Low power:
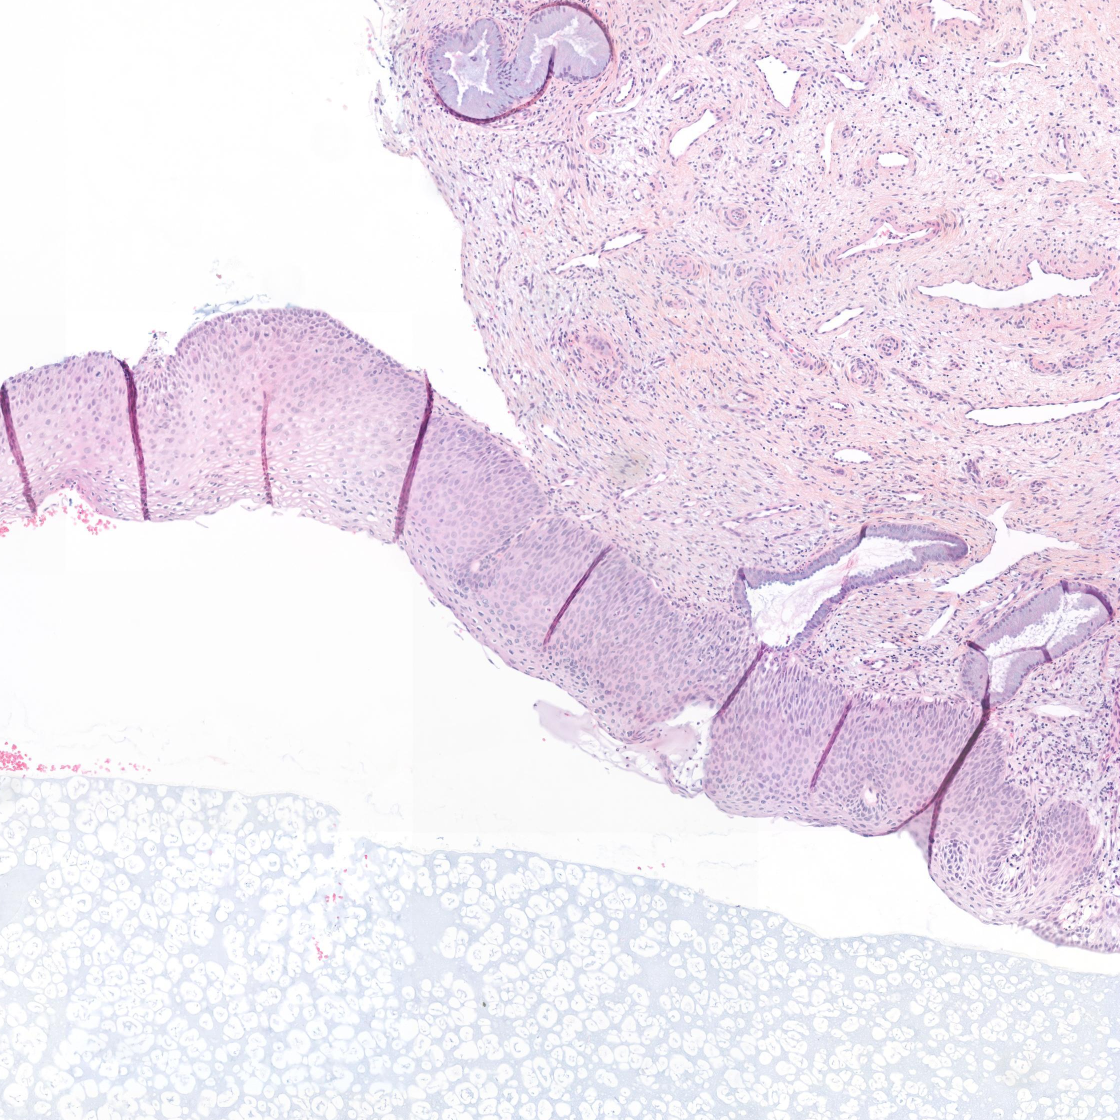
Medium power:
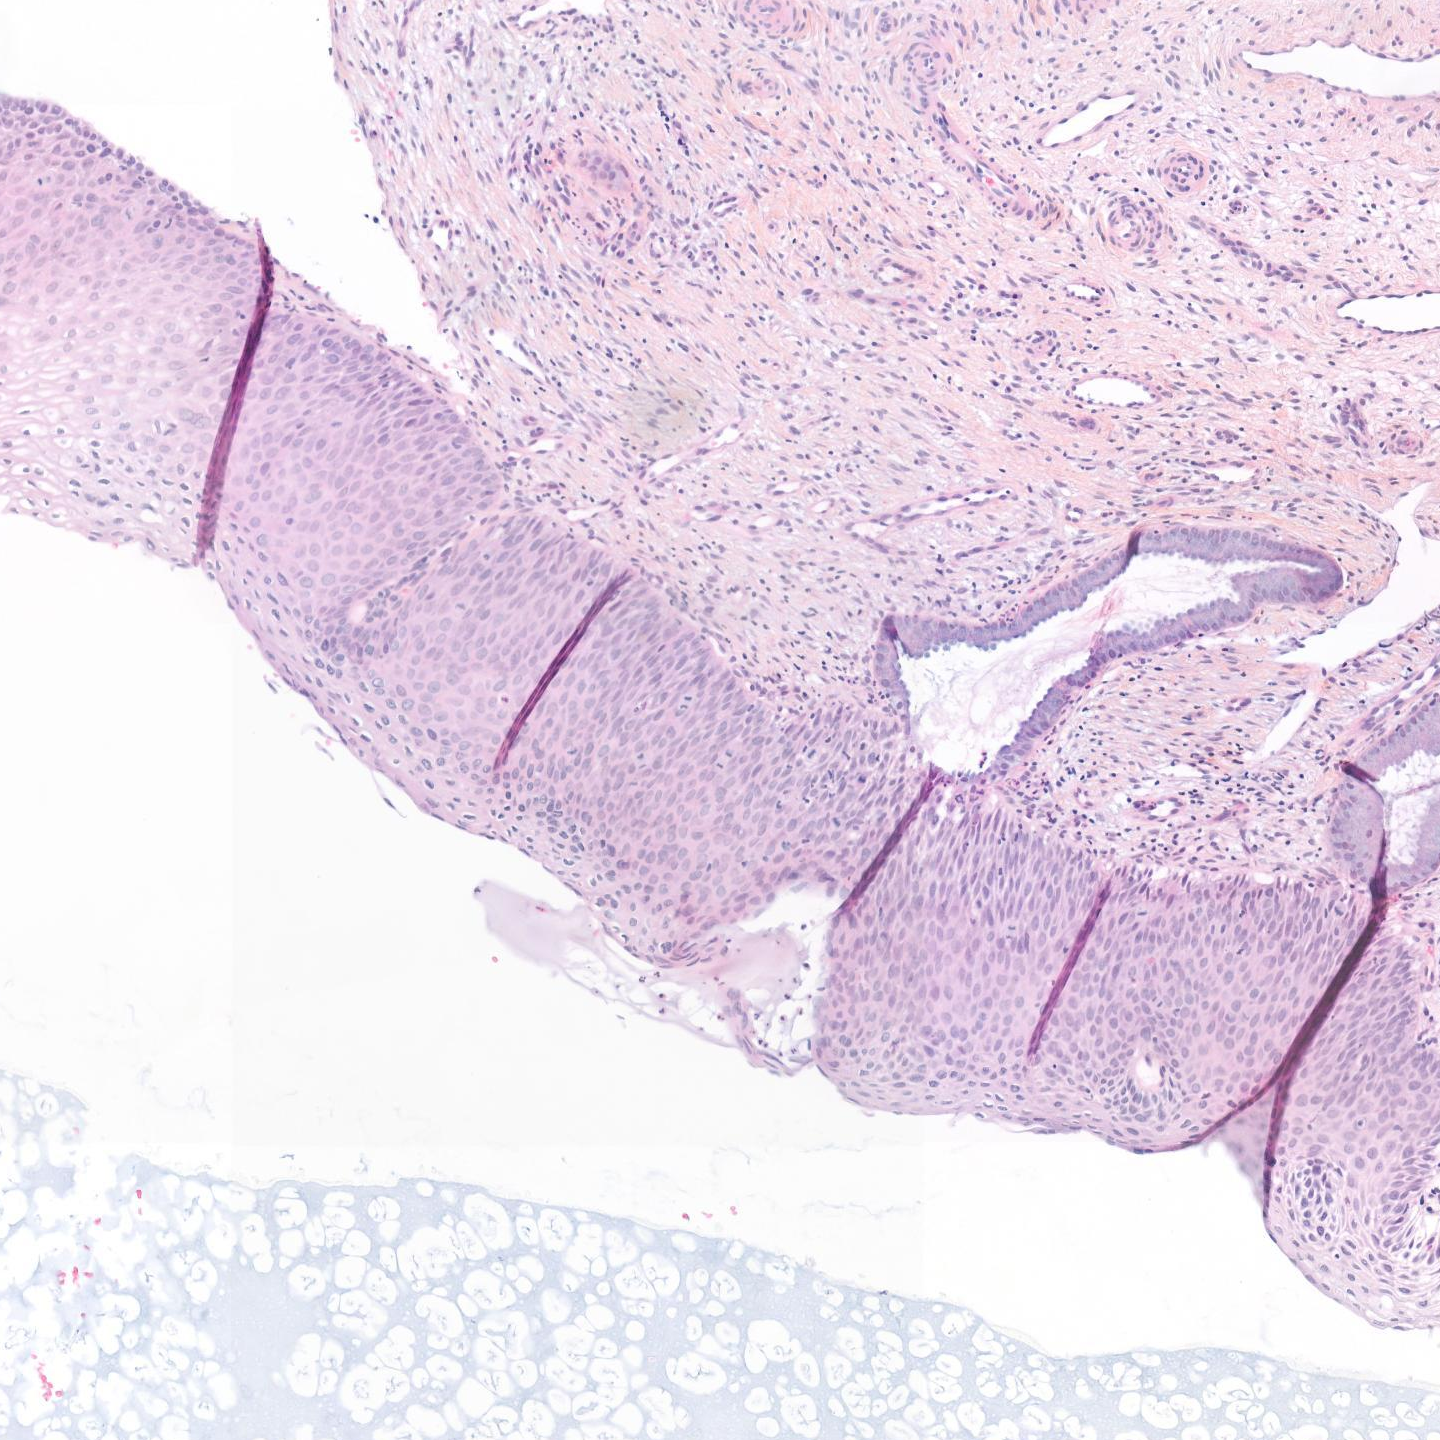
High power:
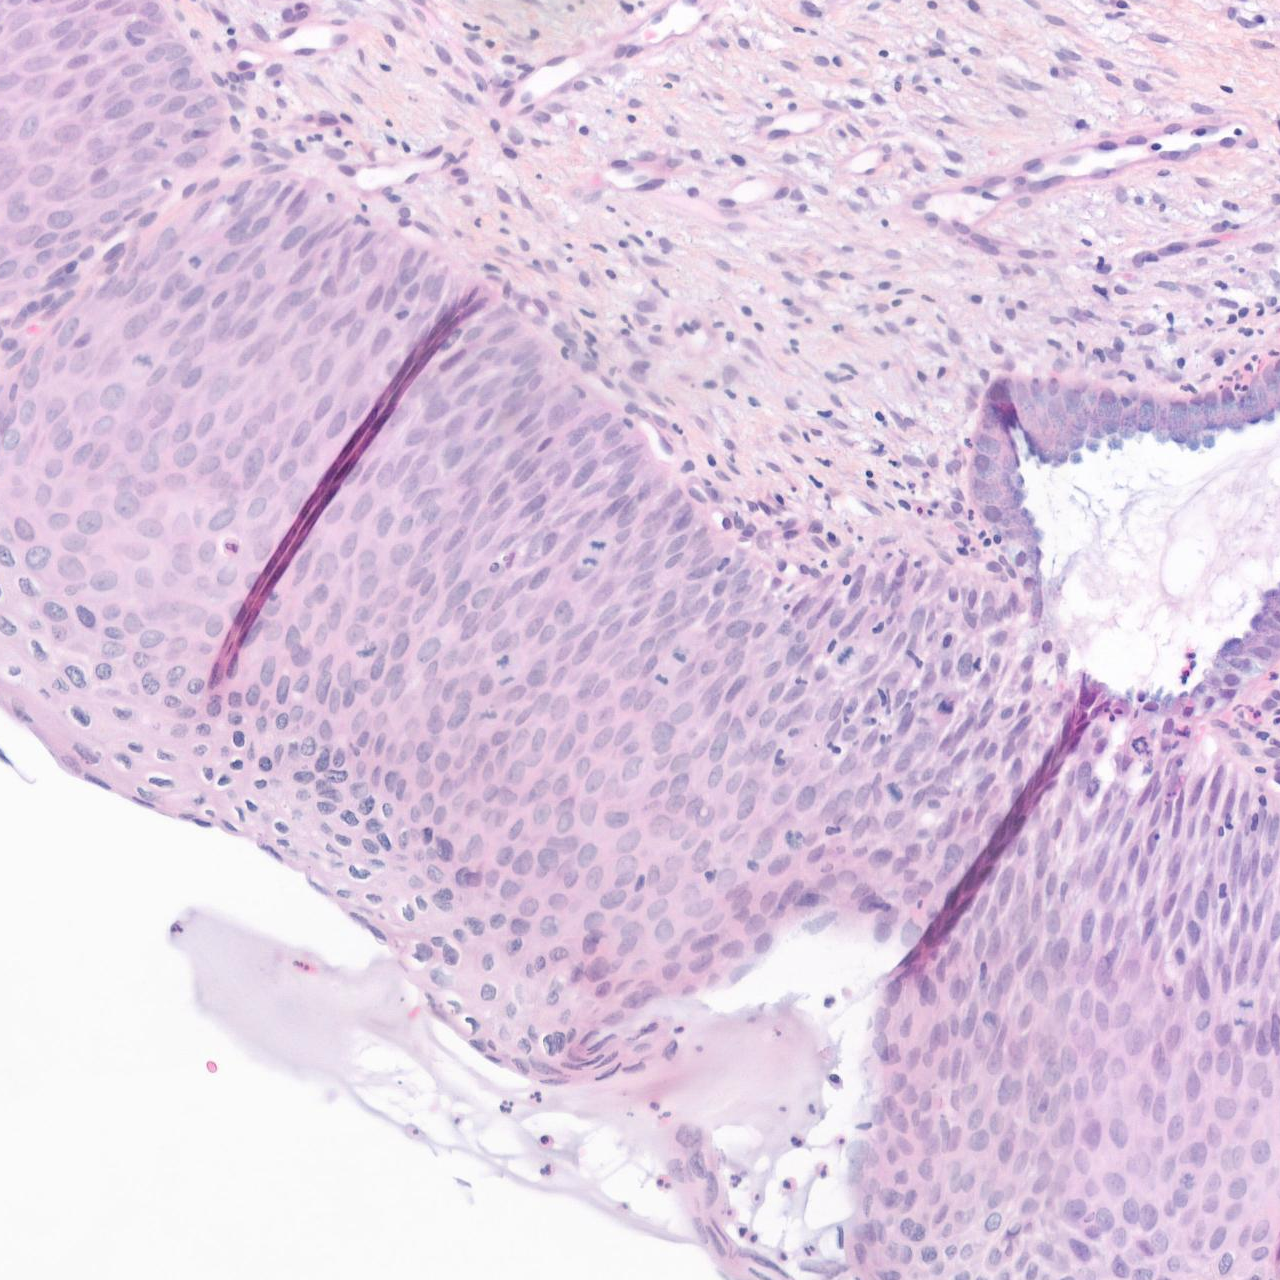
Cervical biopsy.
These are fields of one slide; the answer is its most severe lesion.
Slide grade: high-grade squamous intraepithelial lesion.